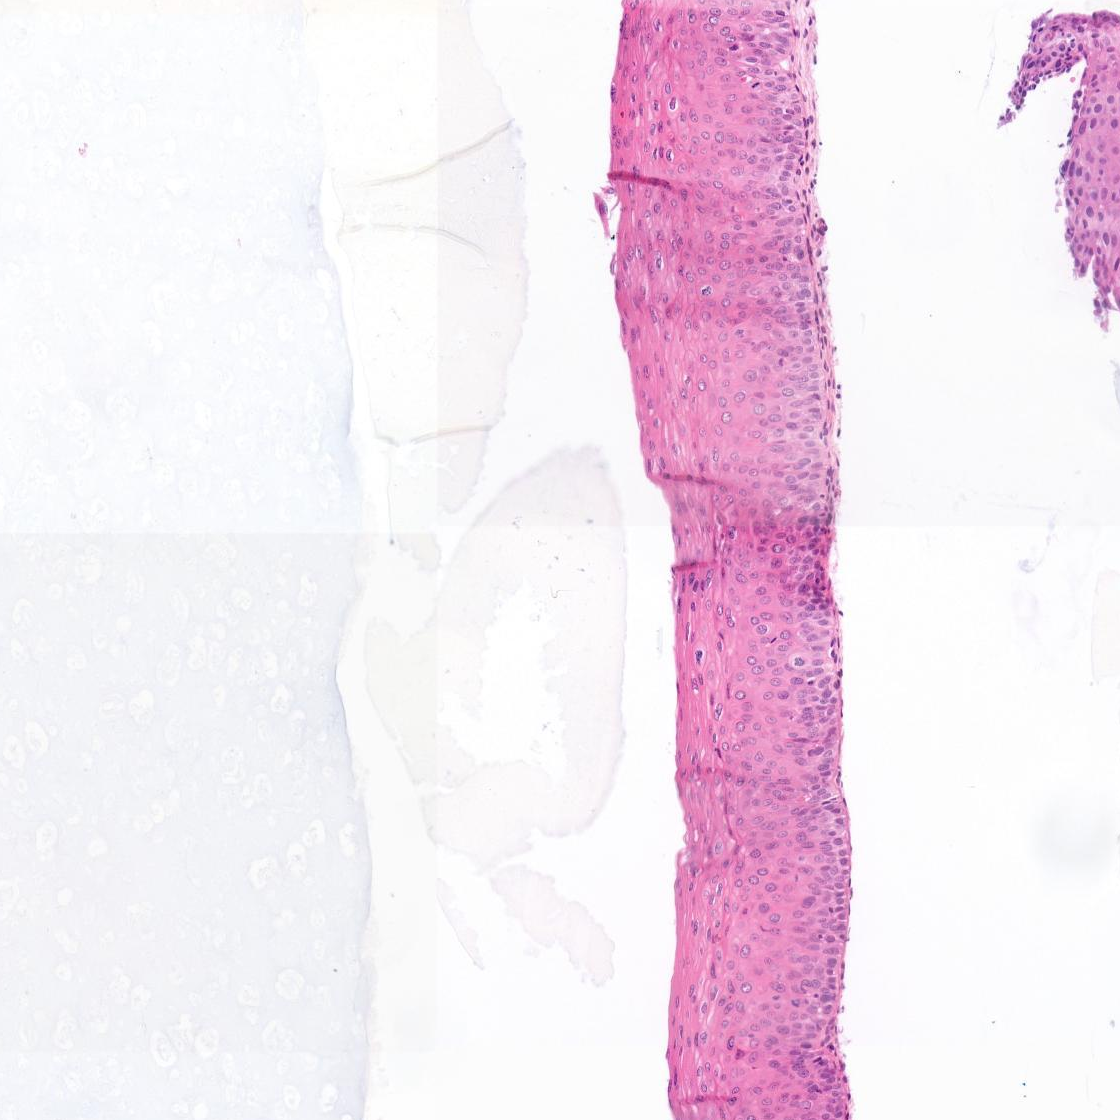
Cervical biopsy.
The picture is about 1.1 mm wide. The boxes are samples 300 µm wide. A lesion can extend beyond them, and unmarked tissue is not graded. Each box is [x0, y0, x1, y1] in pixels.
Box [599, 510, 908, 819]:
Low-grade squamous intraepithelial lesion.